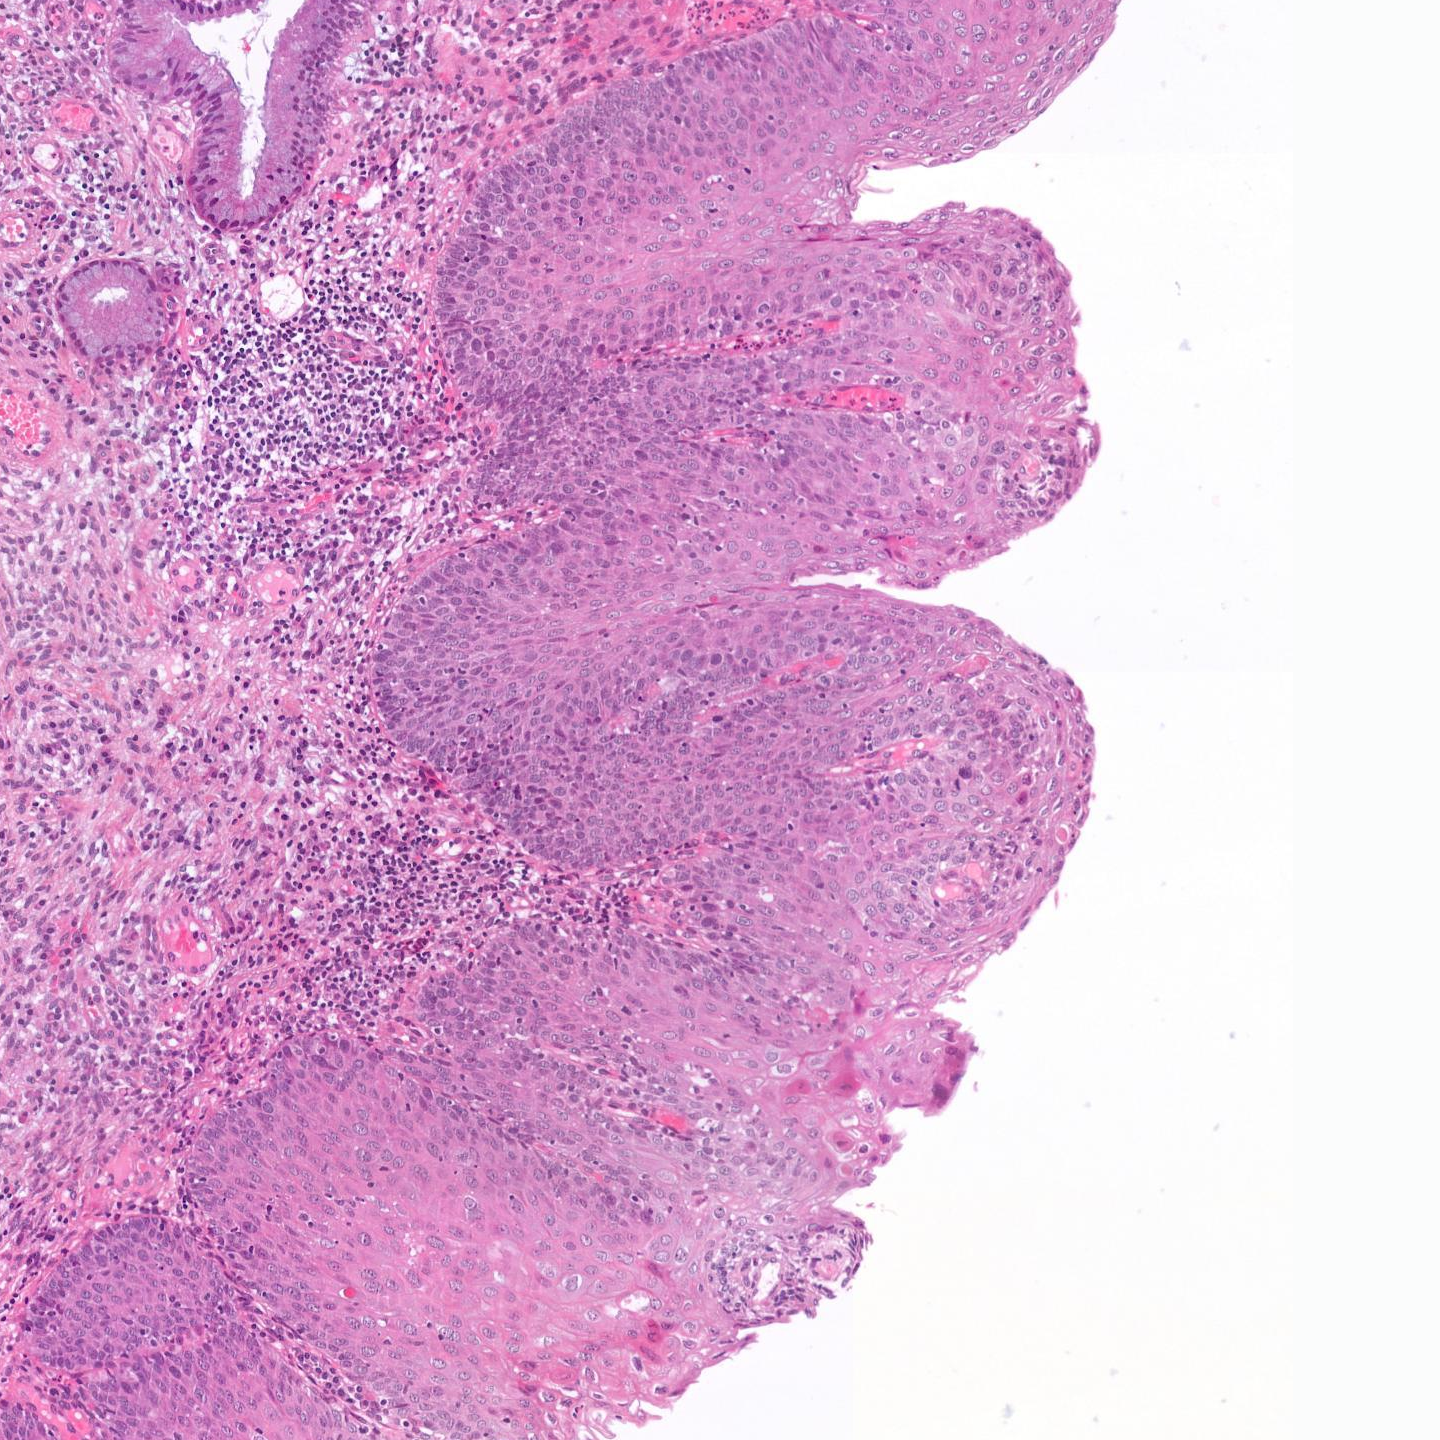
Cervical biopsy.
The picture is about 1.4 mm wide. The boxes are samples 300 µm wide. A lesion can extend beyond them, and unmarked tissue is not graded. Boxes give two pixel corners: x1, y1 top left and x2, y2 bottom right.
High-grade squamous intraepithelial lesion: x1=734 y1=759 x2=1043 y2=1068